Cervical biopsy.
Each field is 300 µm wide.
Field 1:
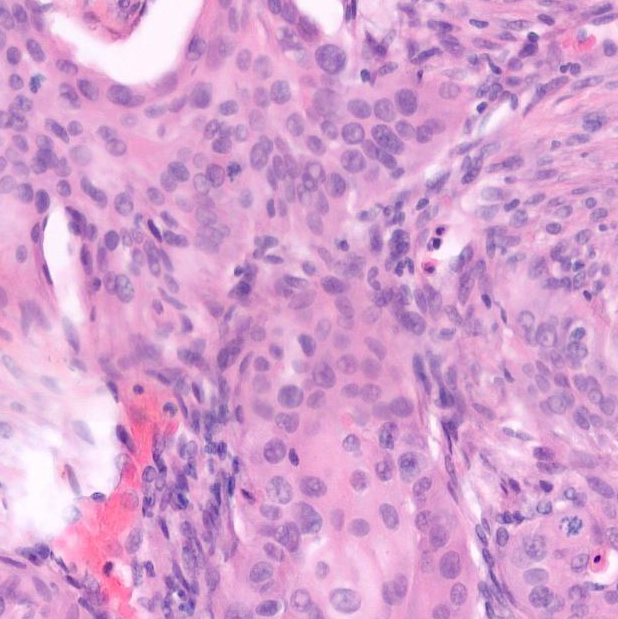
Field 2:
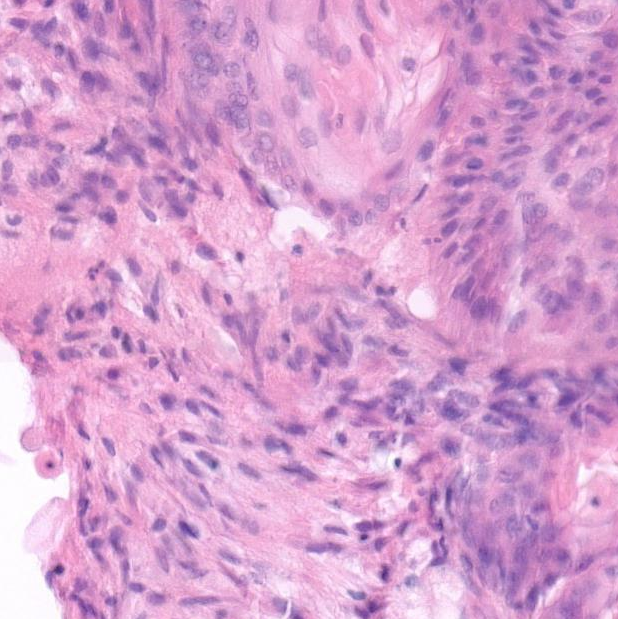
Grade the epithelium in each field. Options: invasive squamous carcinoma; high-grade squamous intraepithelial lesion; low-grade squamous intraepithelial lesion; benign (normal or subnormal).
Field 1: invasive squamous carcinoma.
Field 2: invasive squamous carcinoma.